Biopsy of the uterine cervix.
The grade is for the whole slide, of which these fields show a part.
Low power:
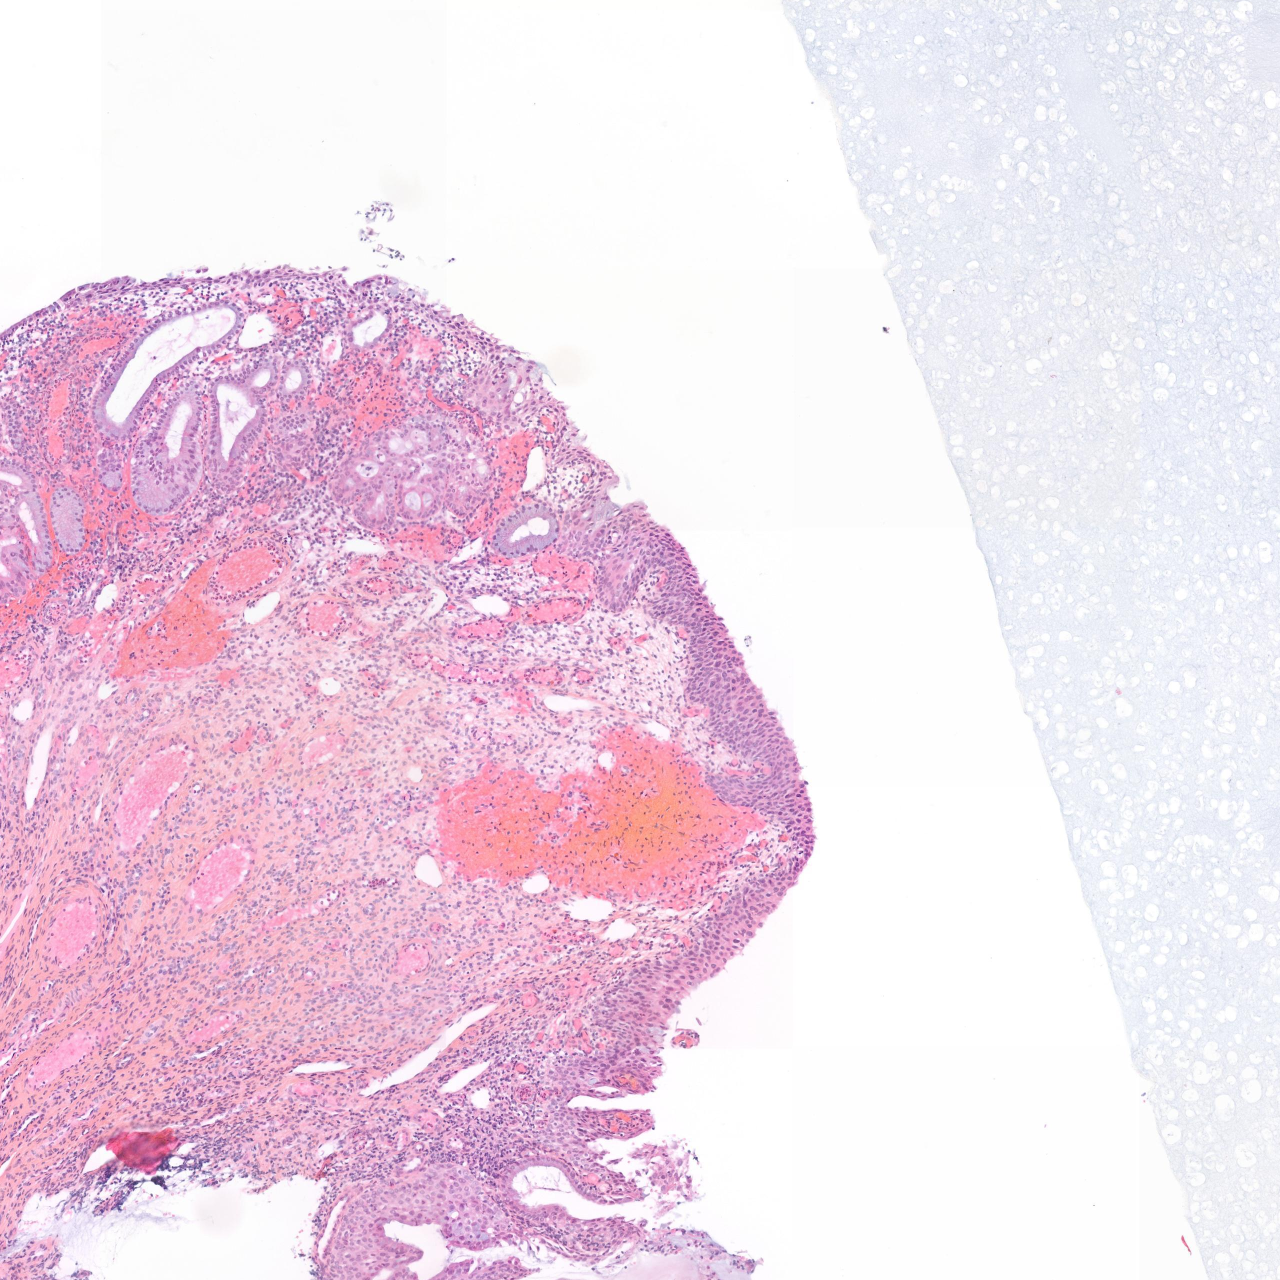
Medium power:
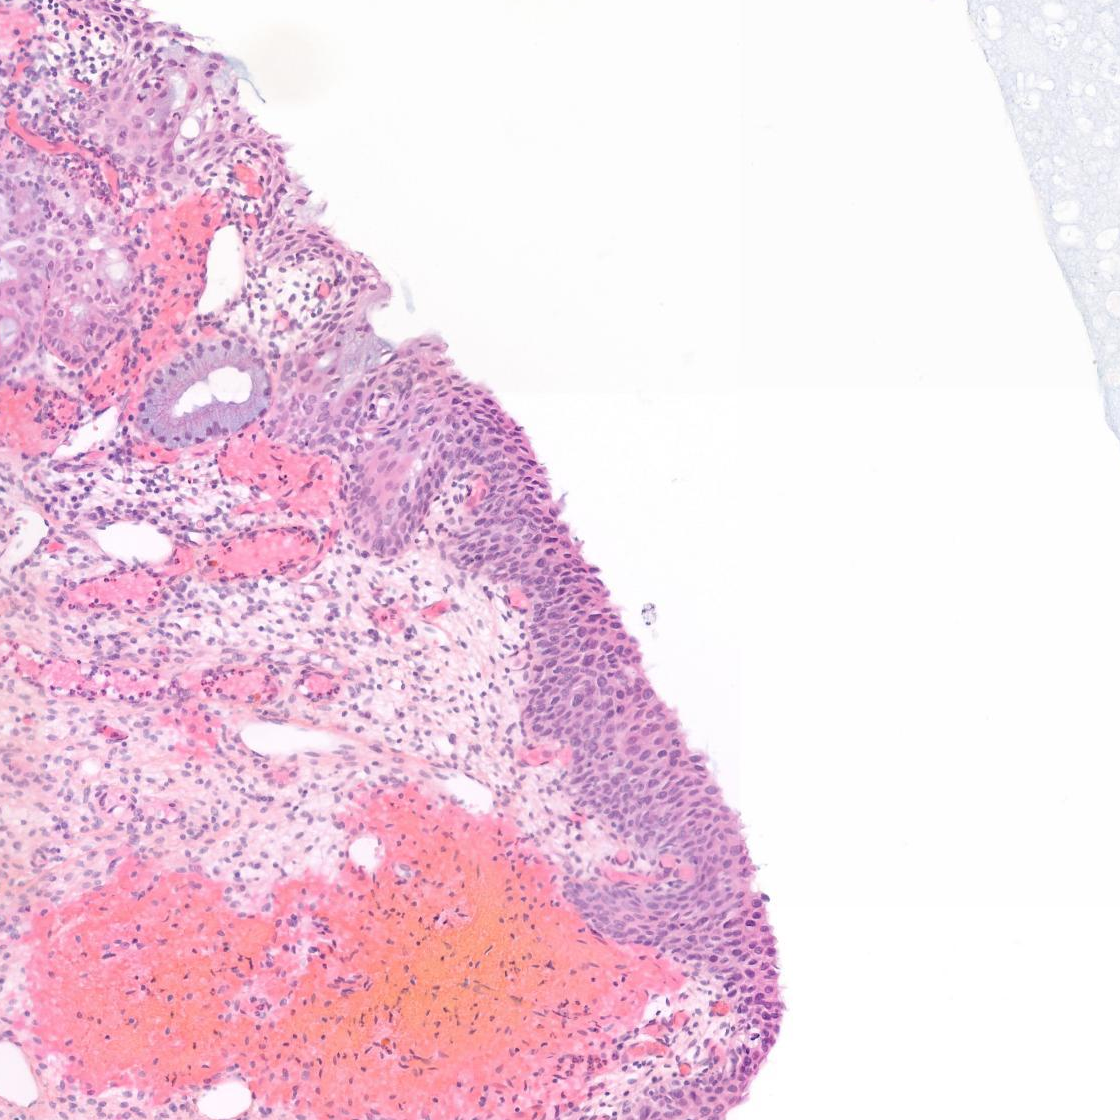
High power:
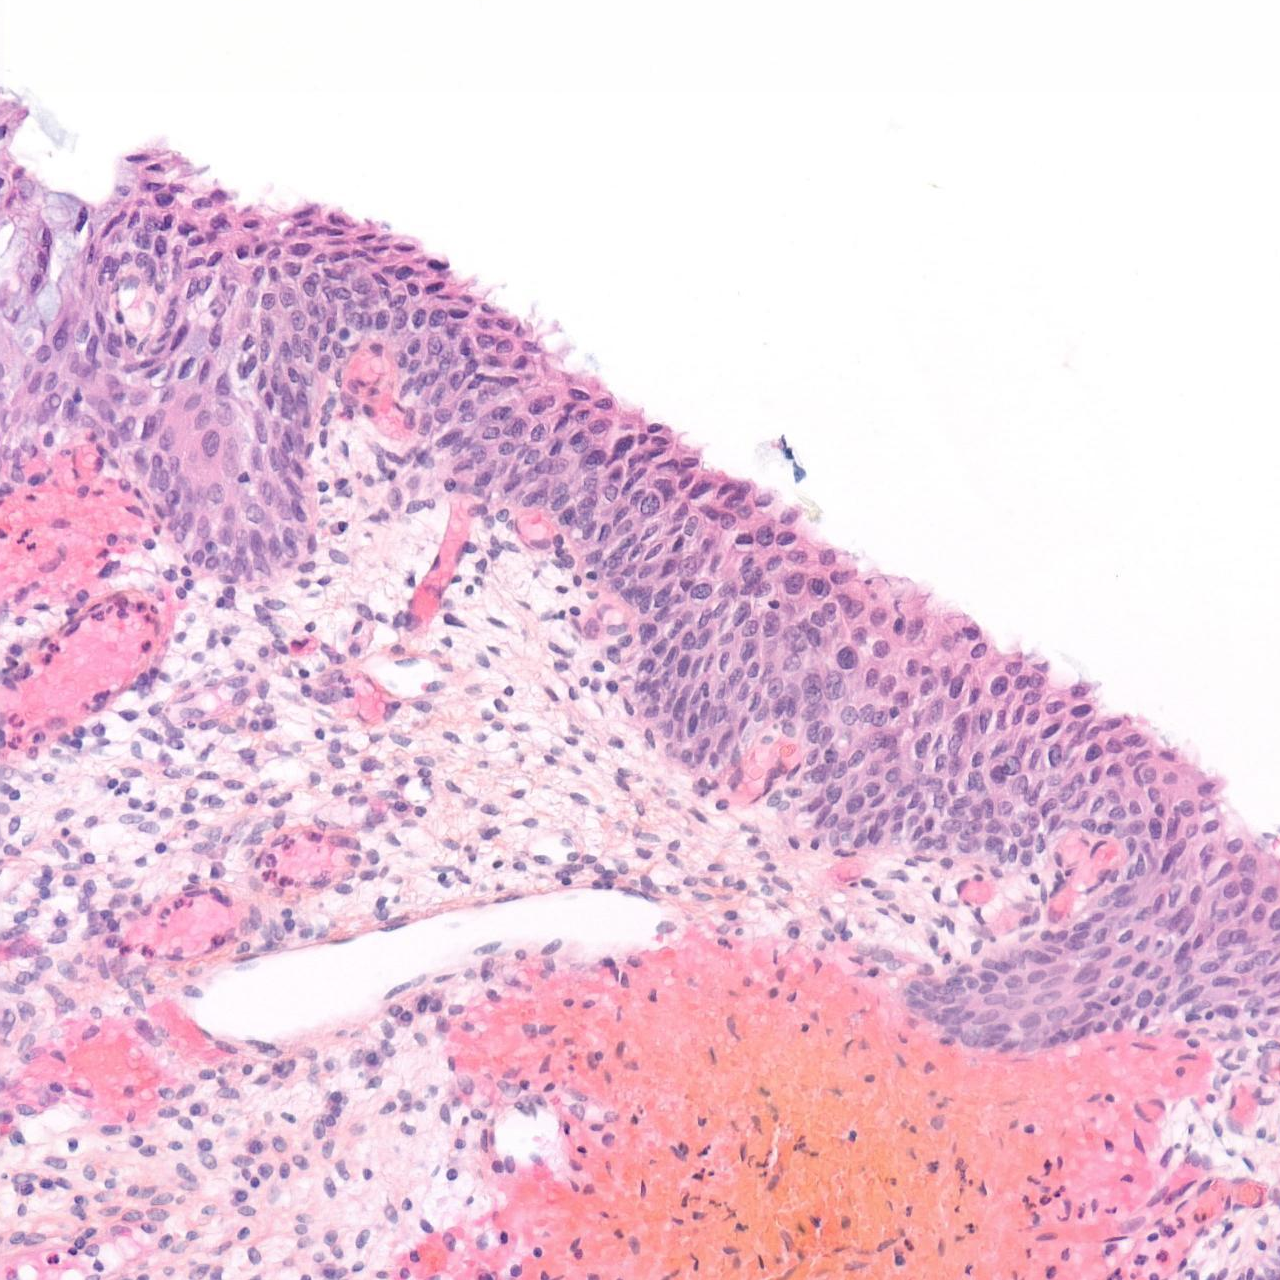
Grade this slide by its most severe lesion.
High-grade squamous intraepithelial lesion.